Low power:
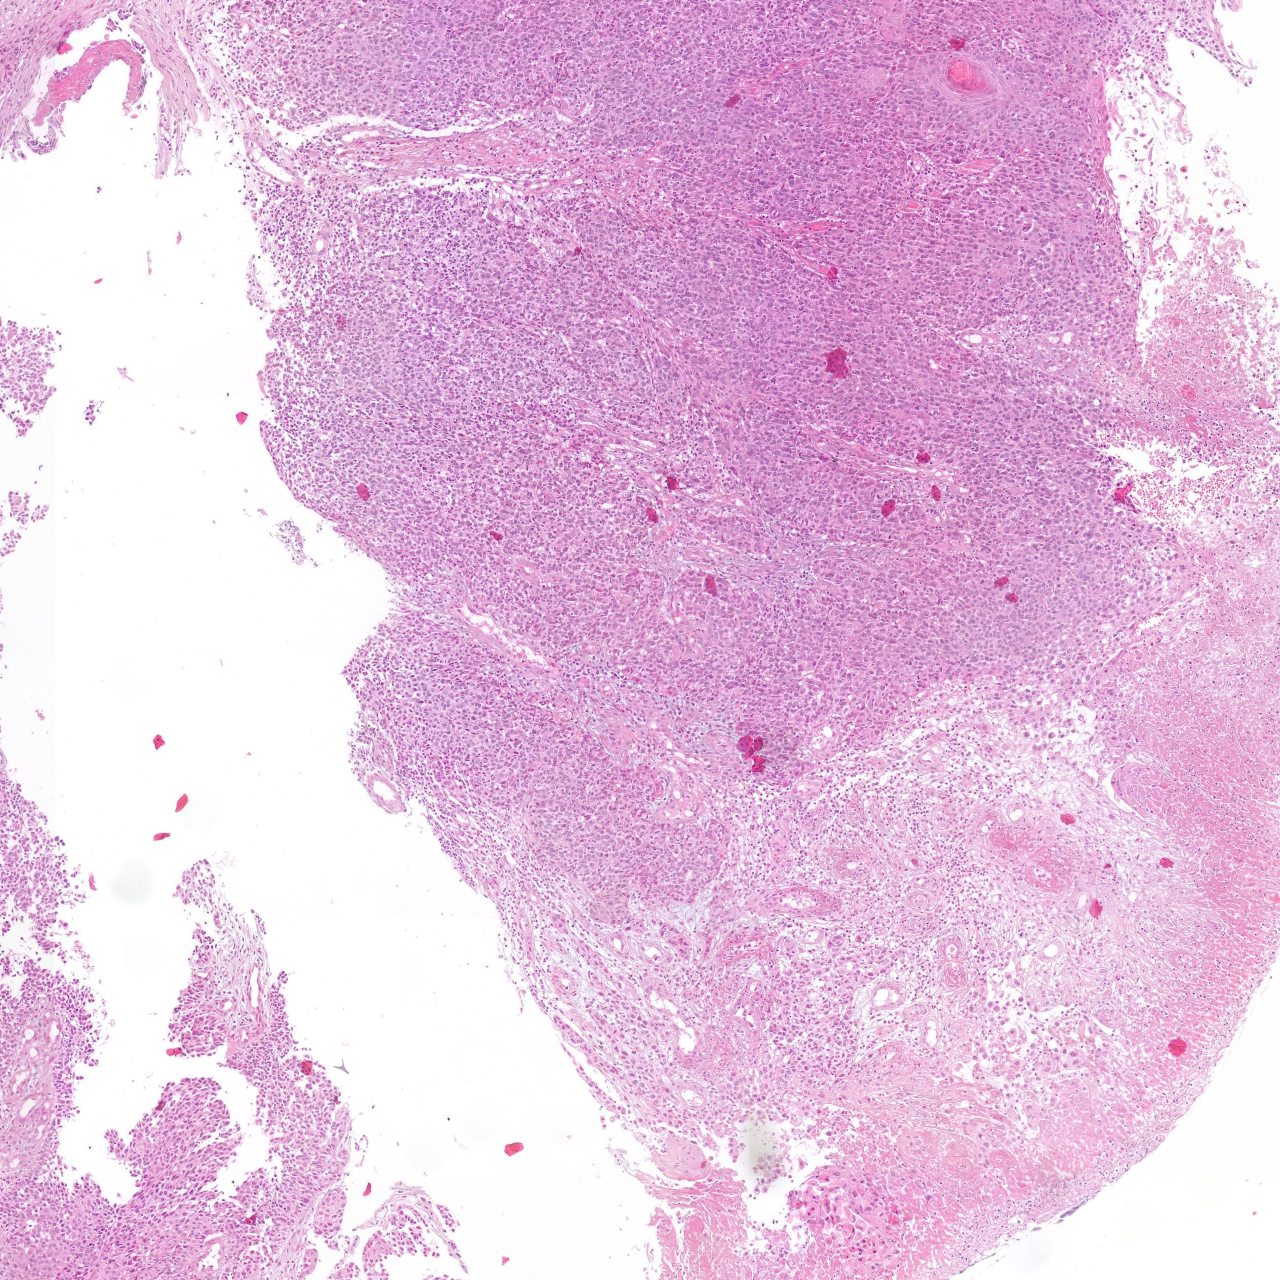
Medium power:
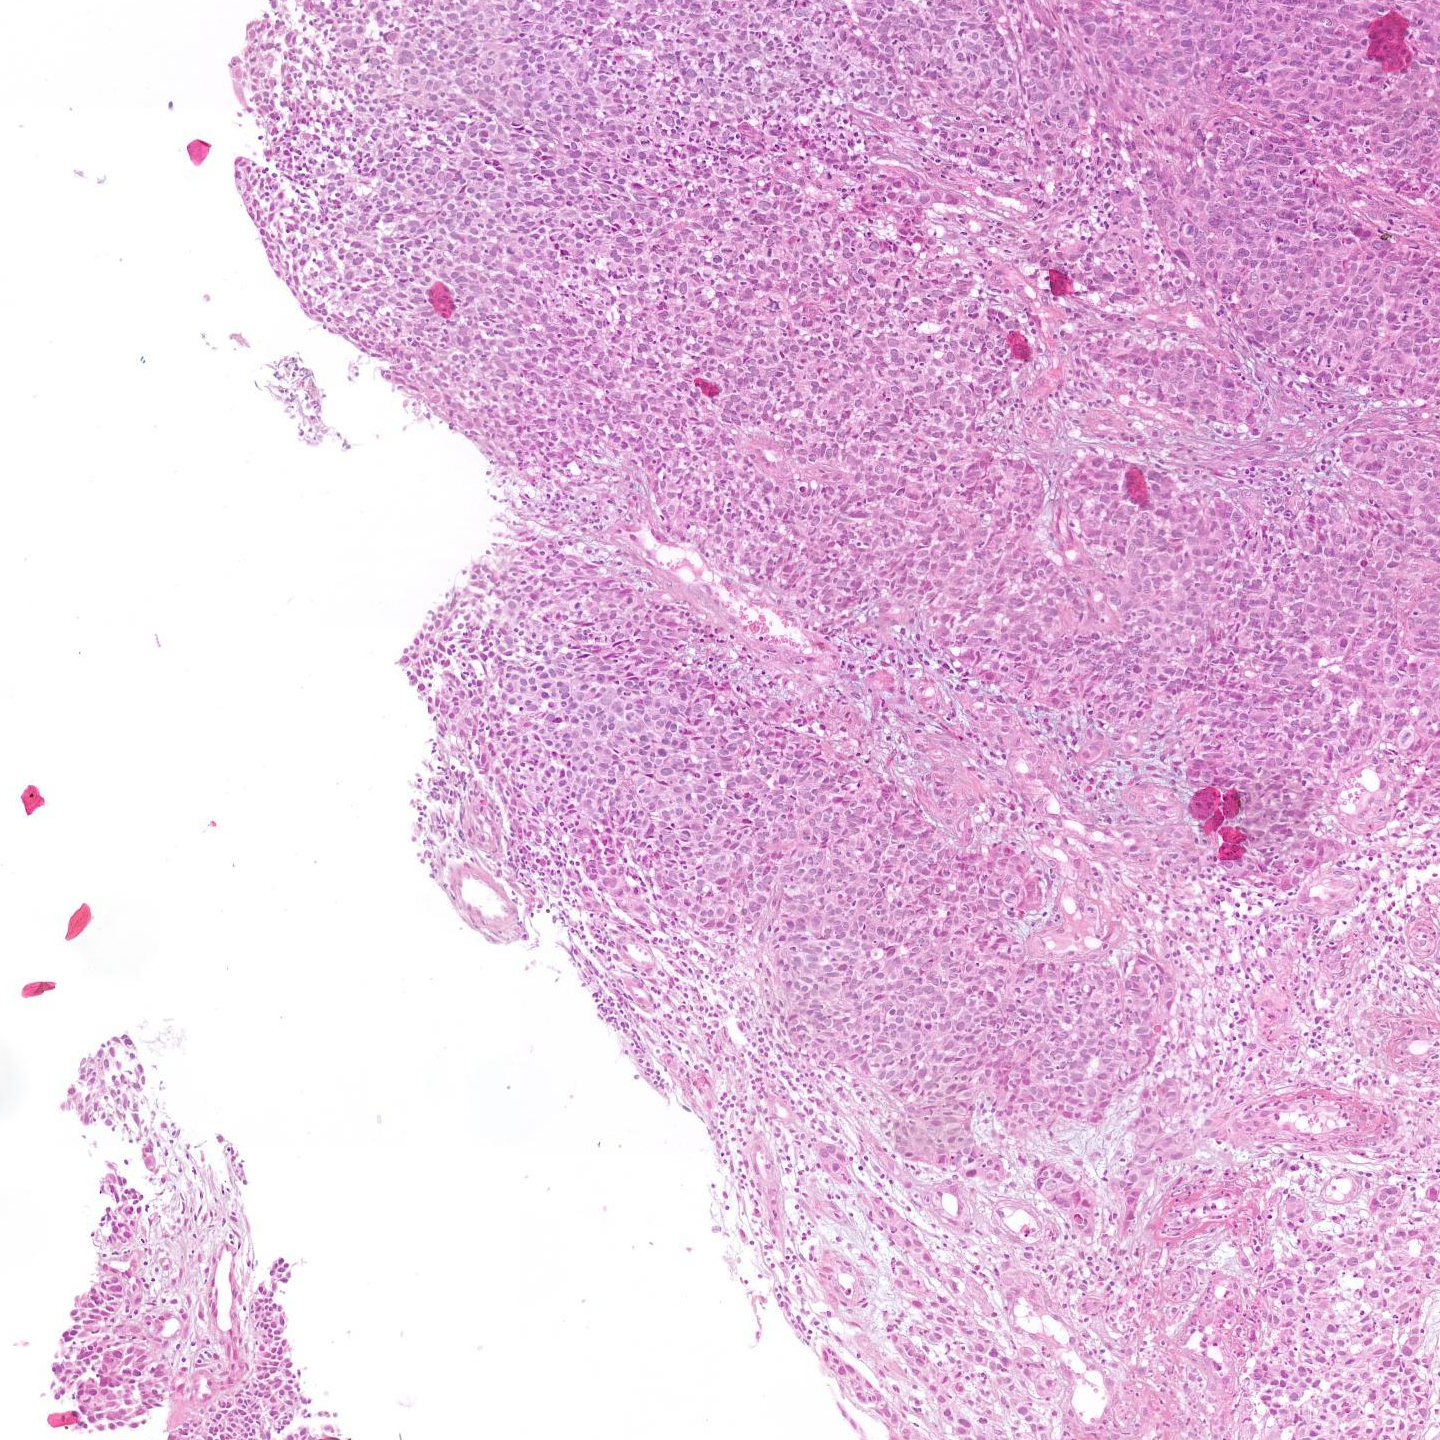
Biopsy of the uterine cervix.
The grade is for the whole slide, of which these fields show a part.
Slide grade: invasive squamous carcinoma.